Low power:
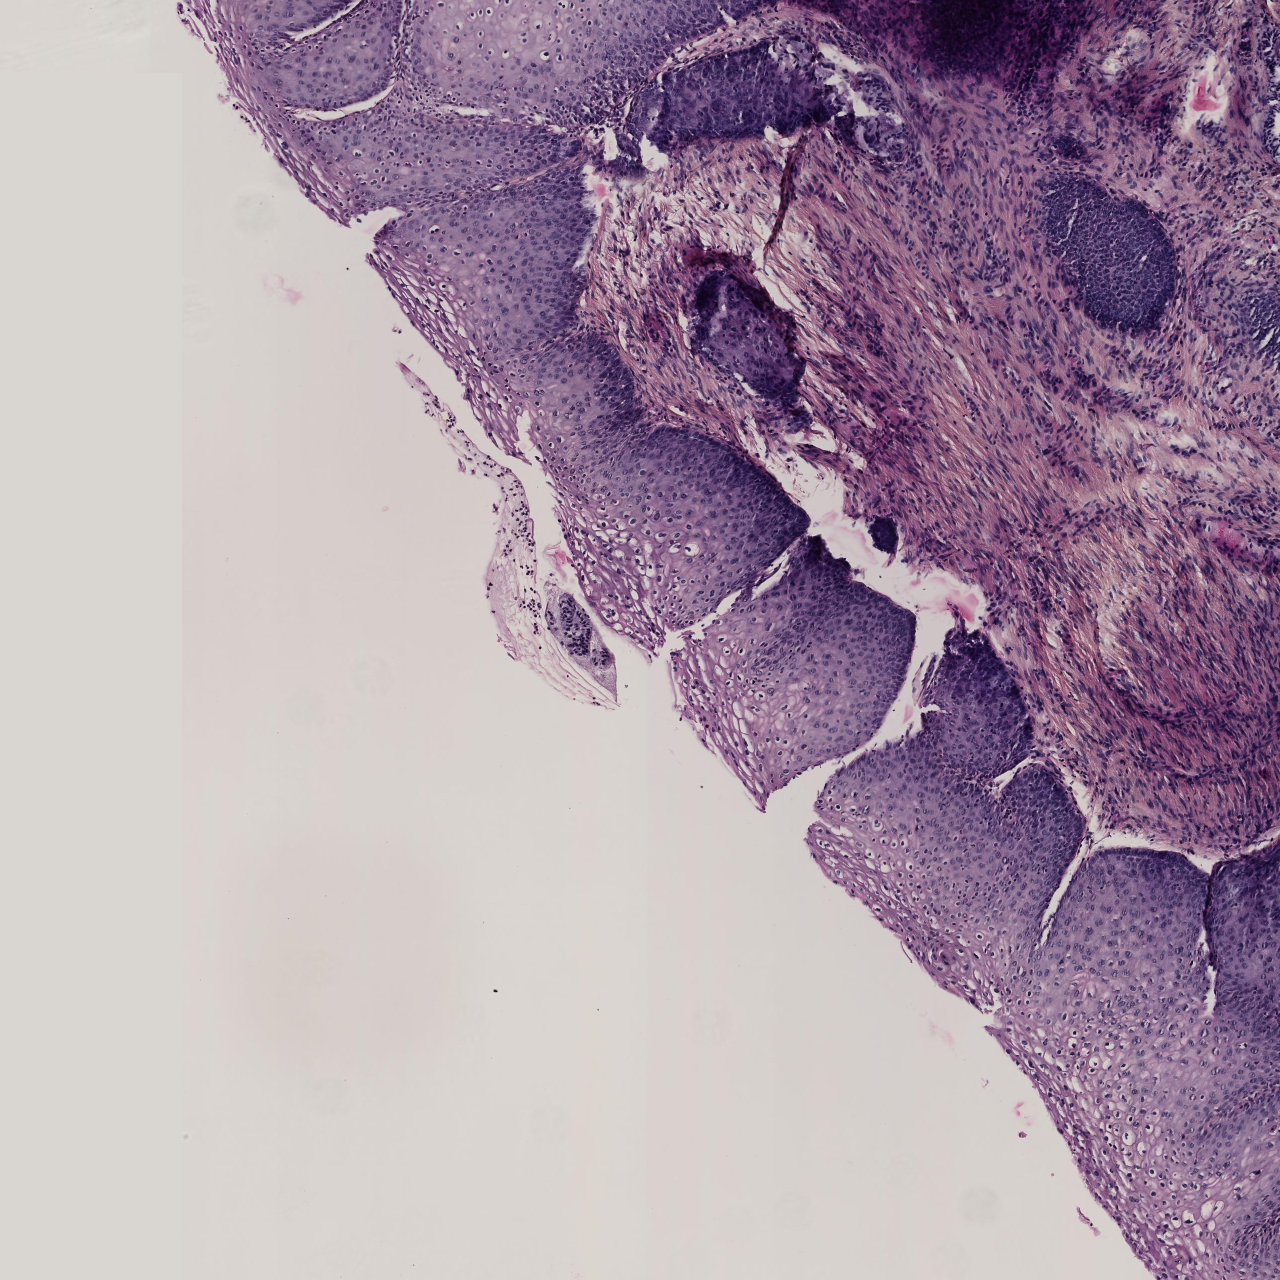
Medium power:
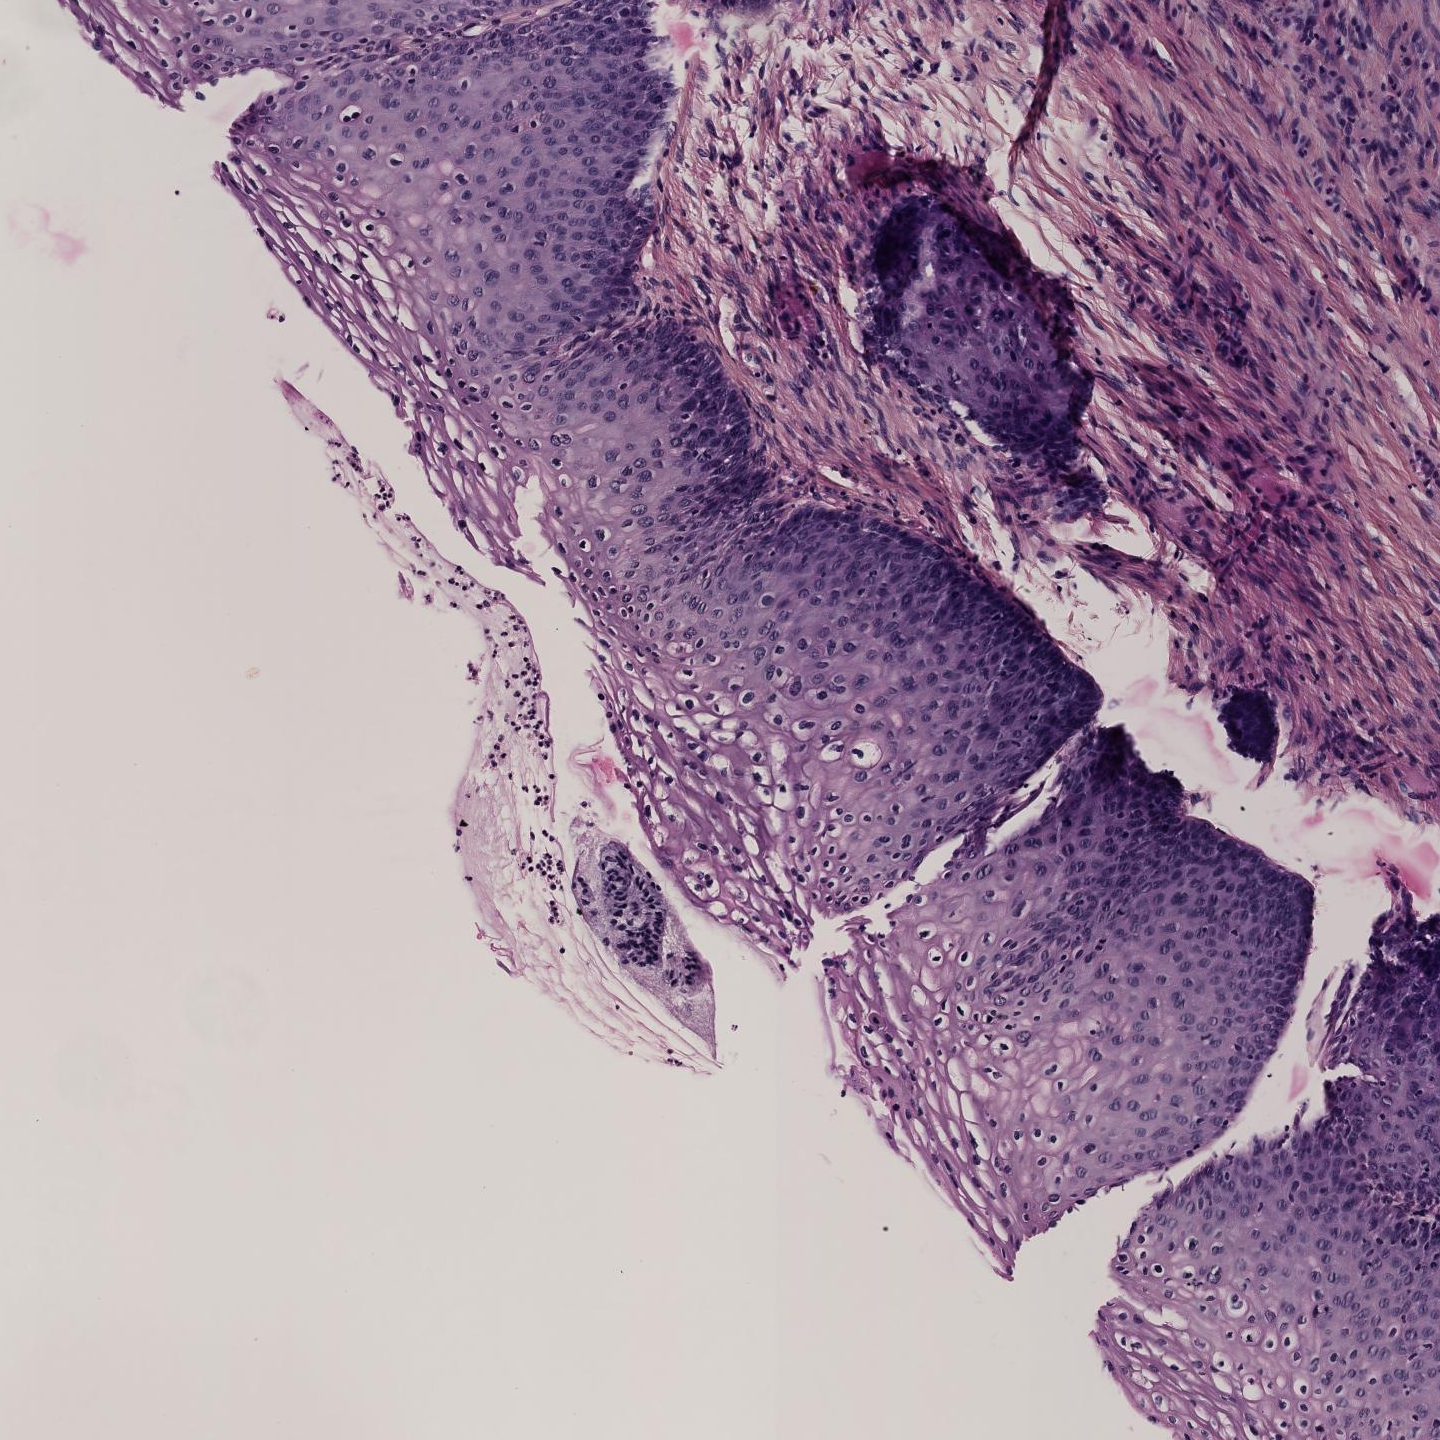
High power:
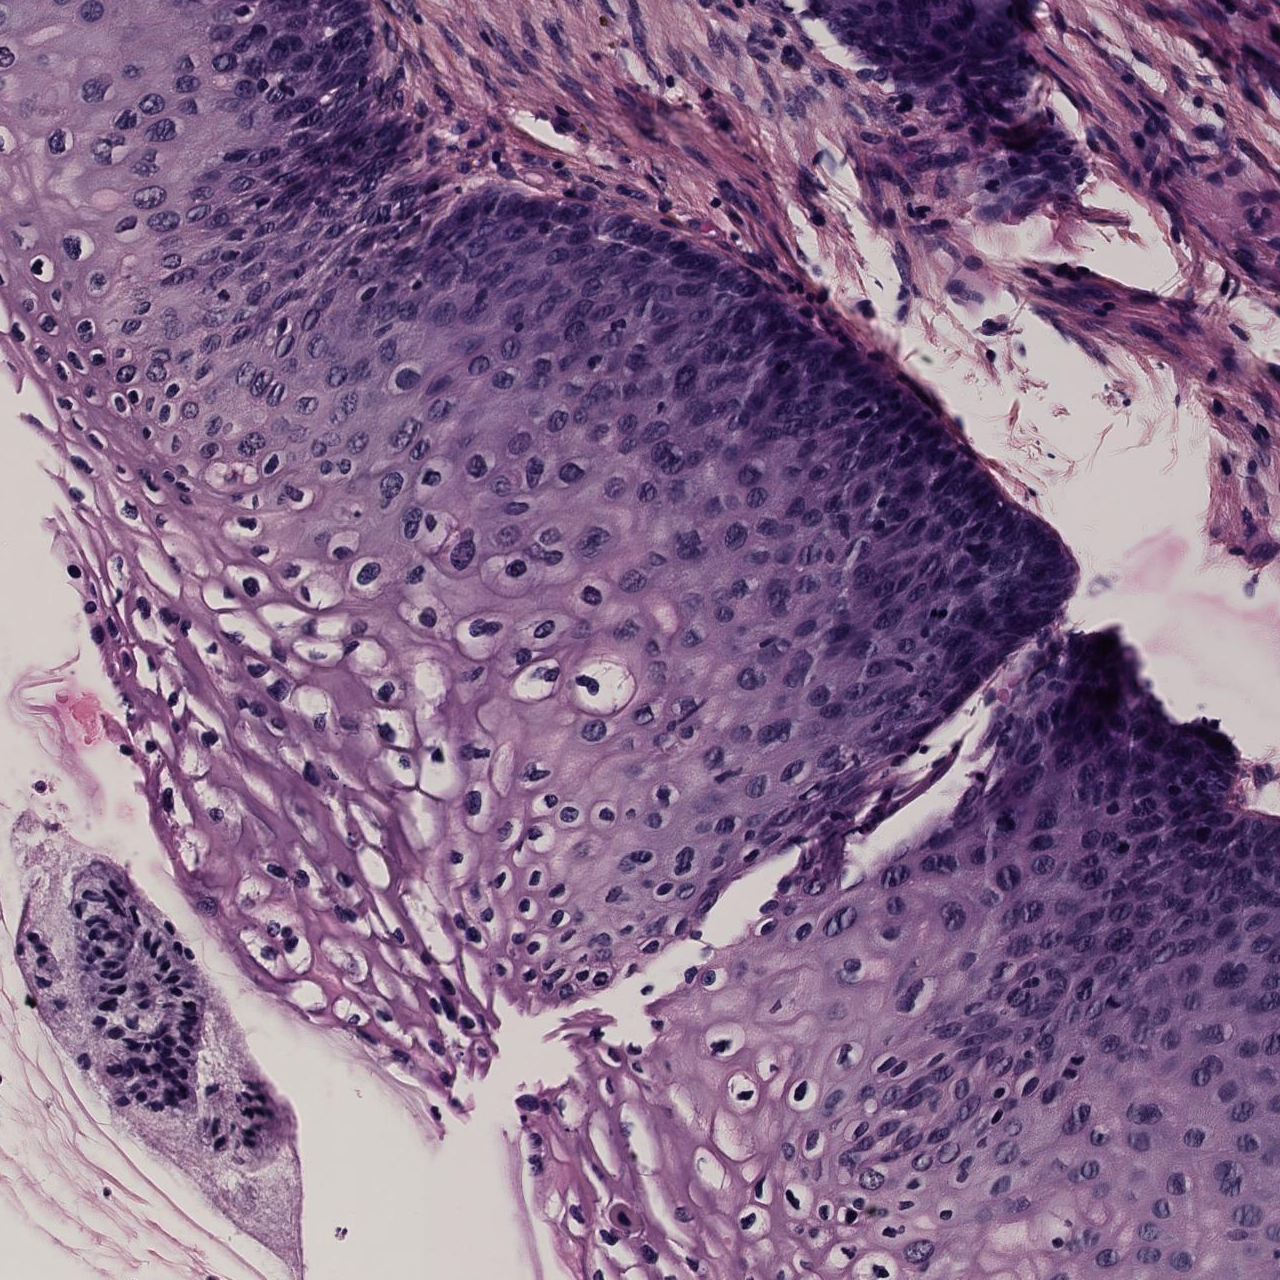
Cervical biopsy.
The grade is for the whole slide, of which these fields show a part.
Slide grade: low-grade squamous intraepithelial lesion.